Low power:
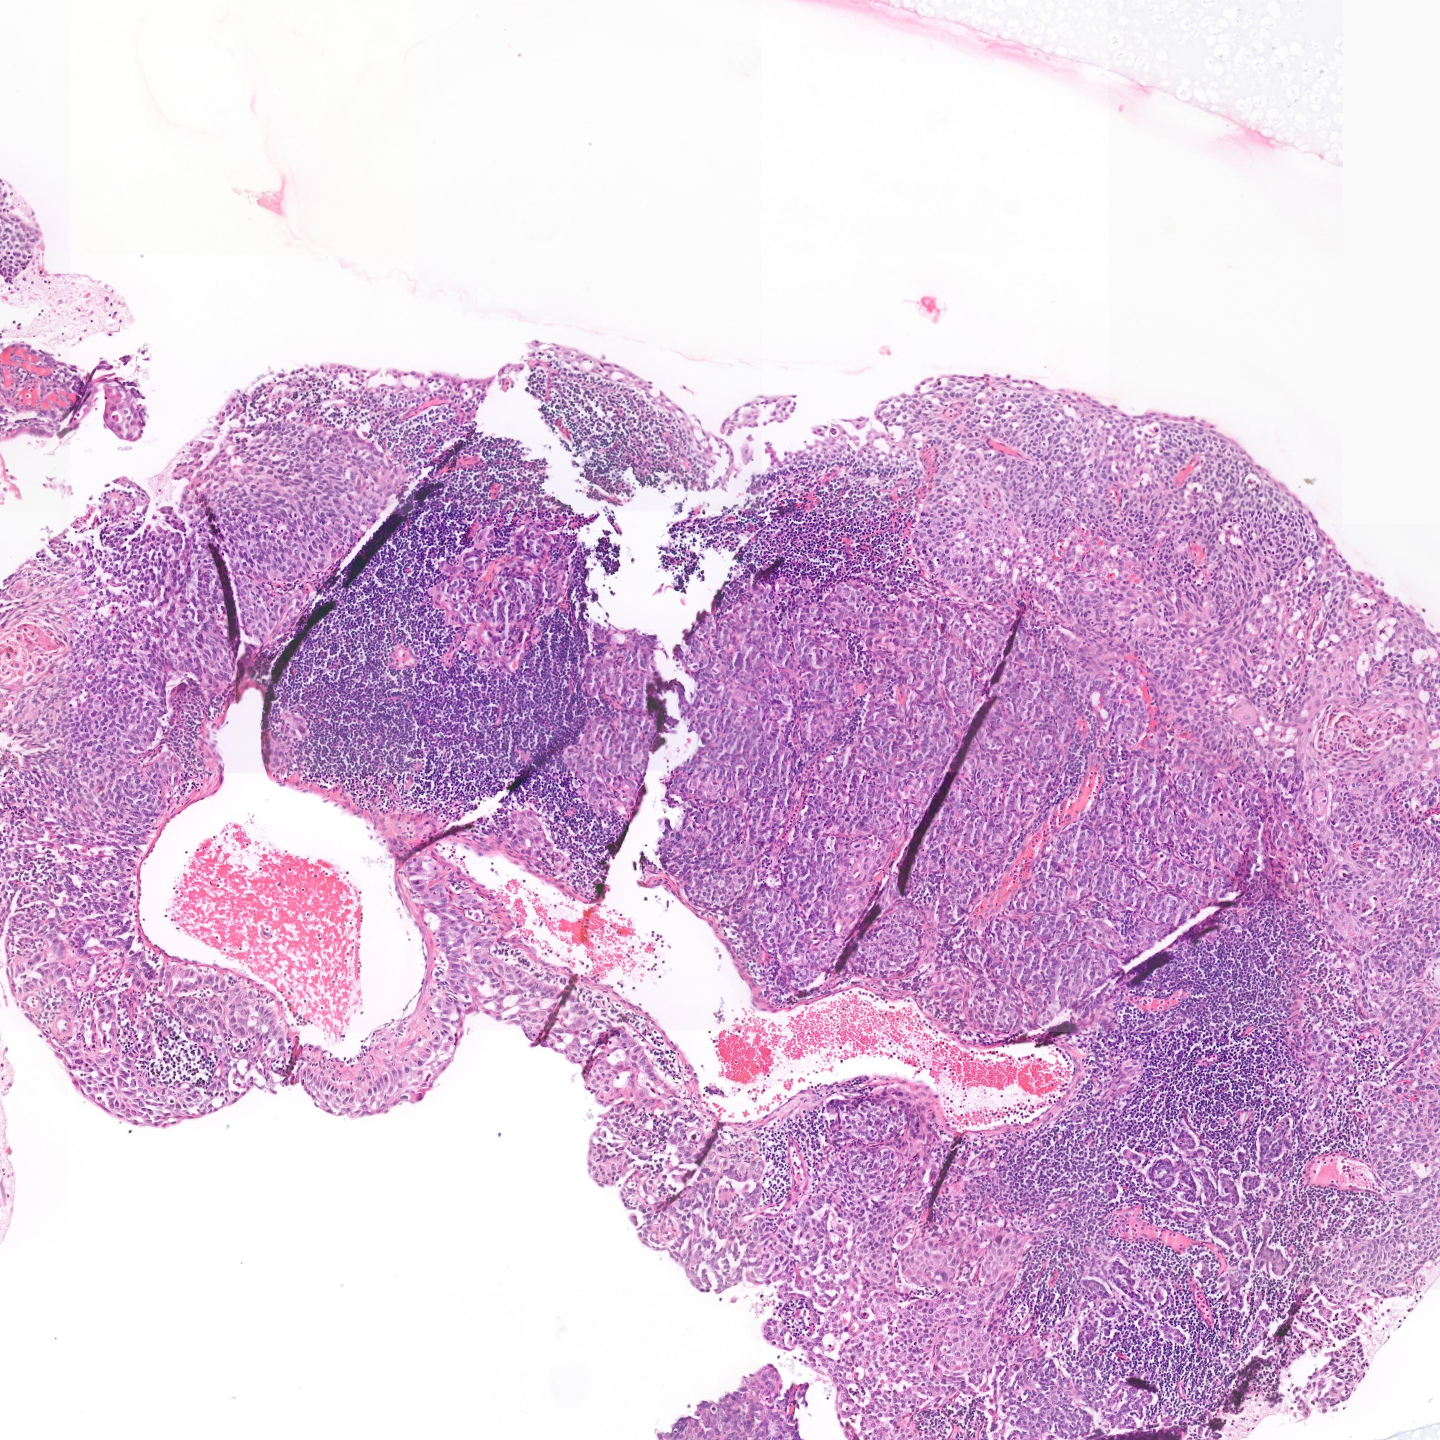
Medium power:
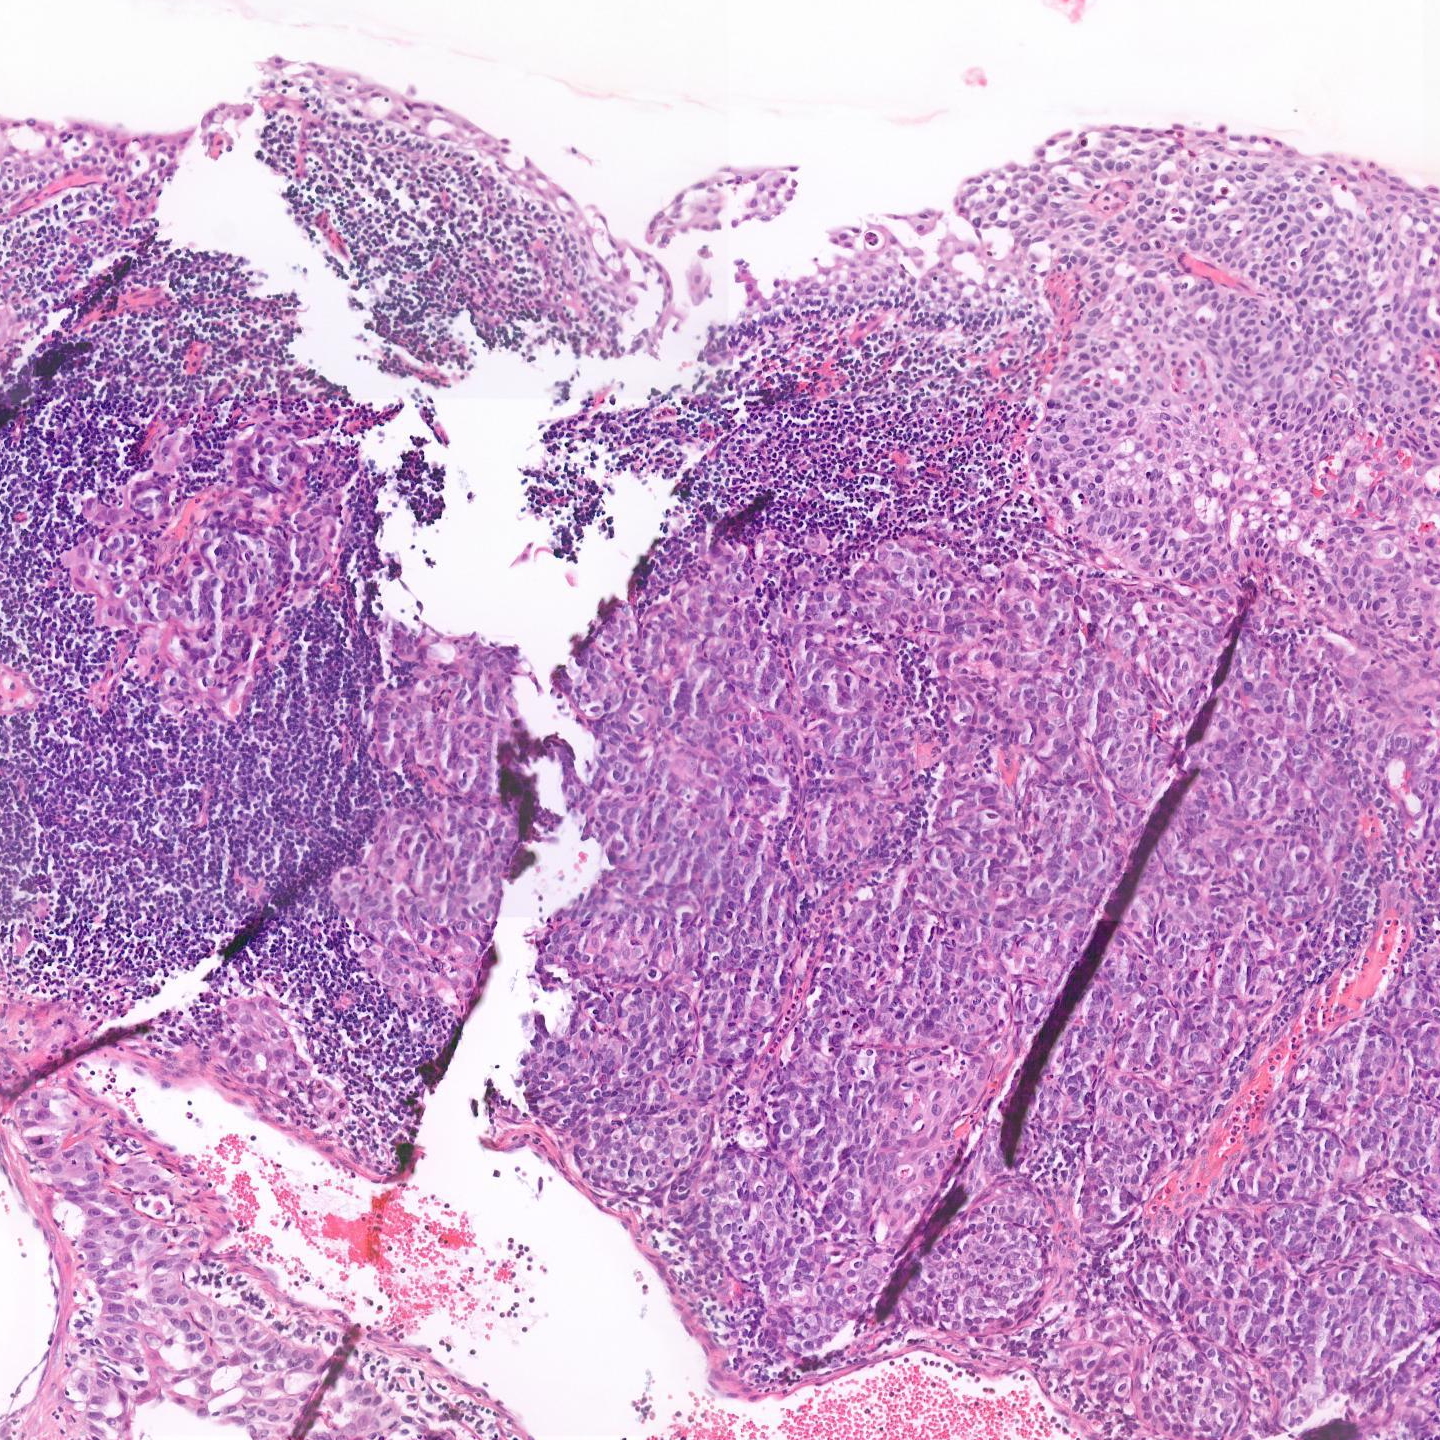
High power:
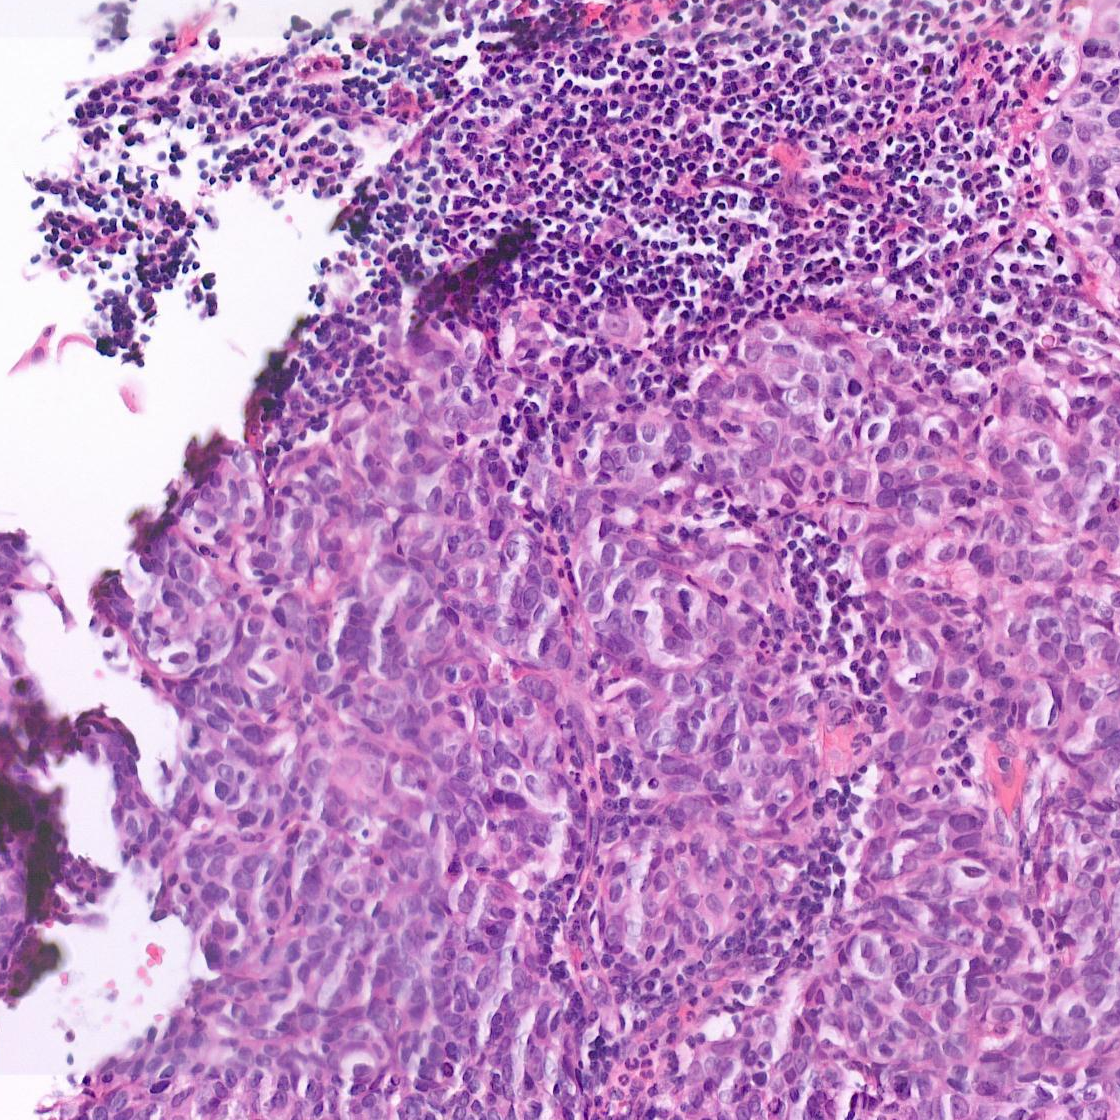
Biopsy of the uterine cervix.
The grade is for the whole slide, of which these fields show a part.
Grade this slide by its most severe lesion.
Most severe finding on the slide: invasive squamous carcinoma.